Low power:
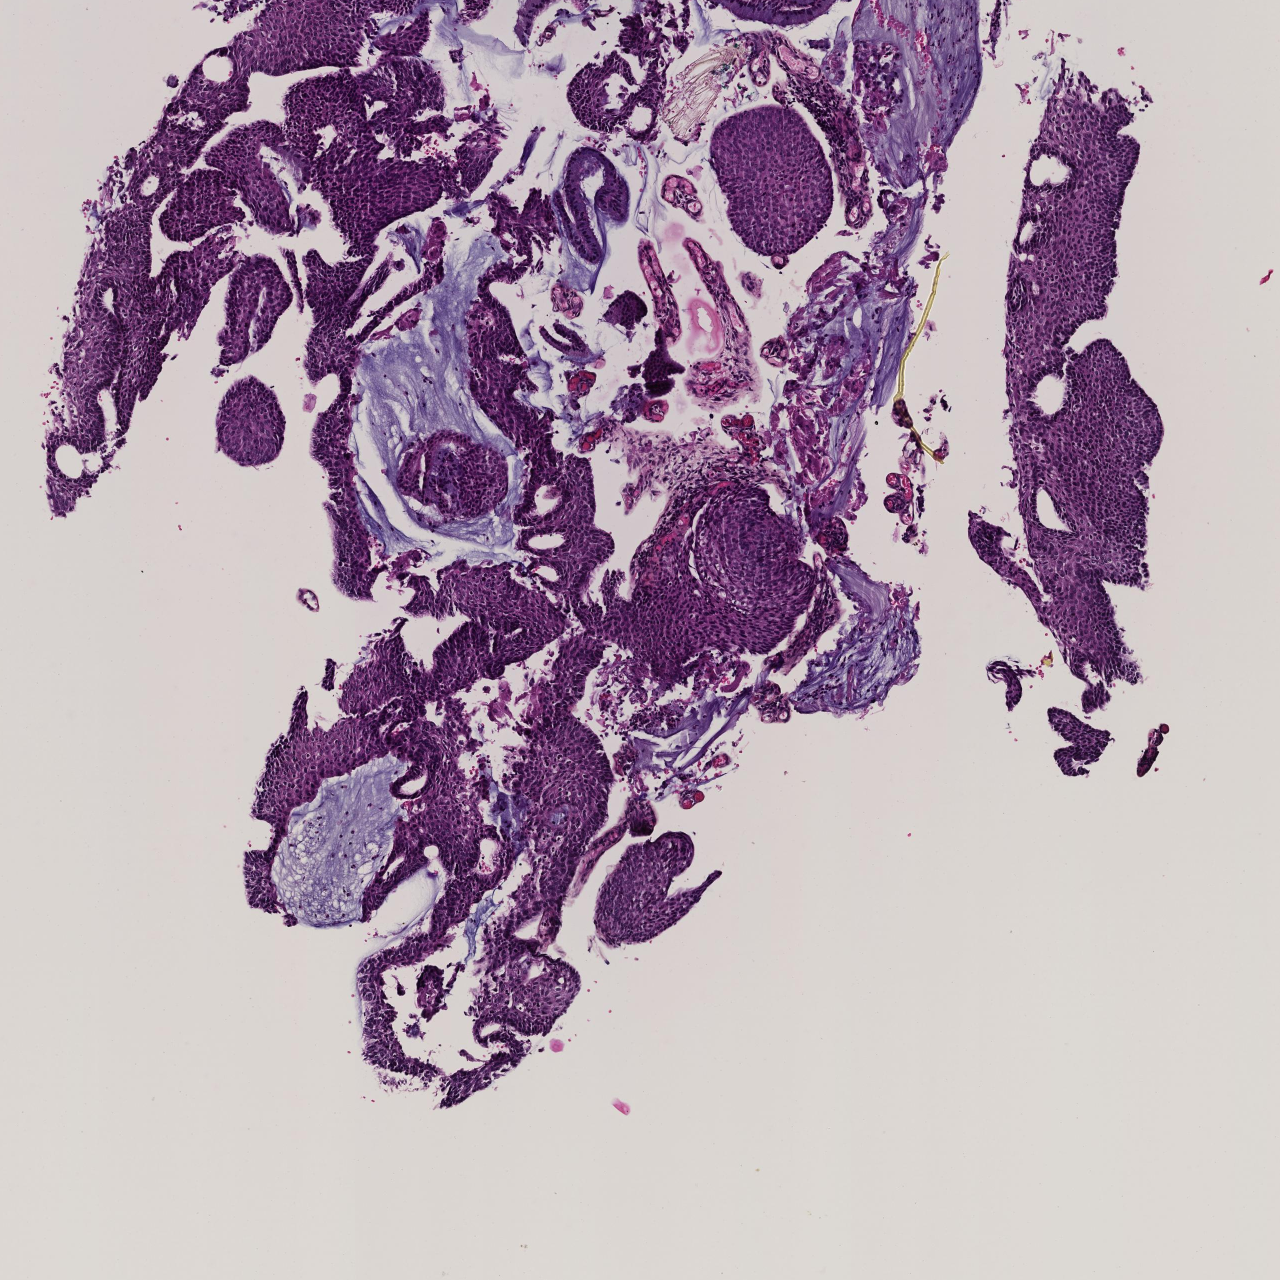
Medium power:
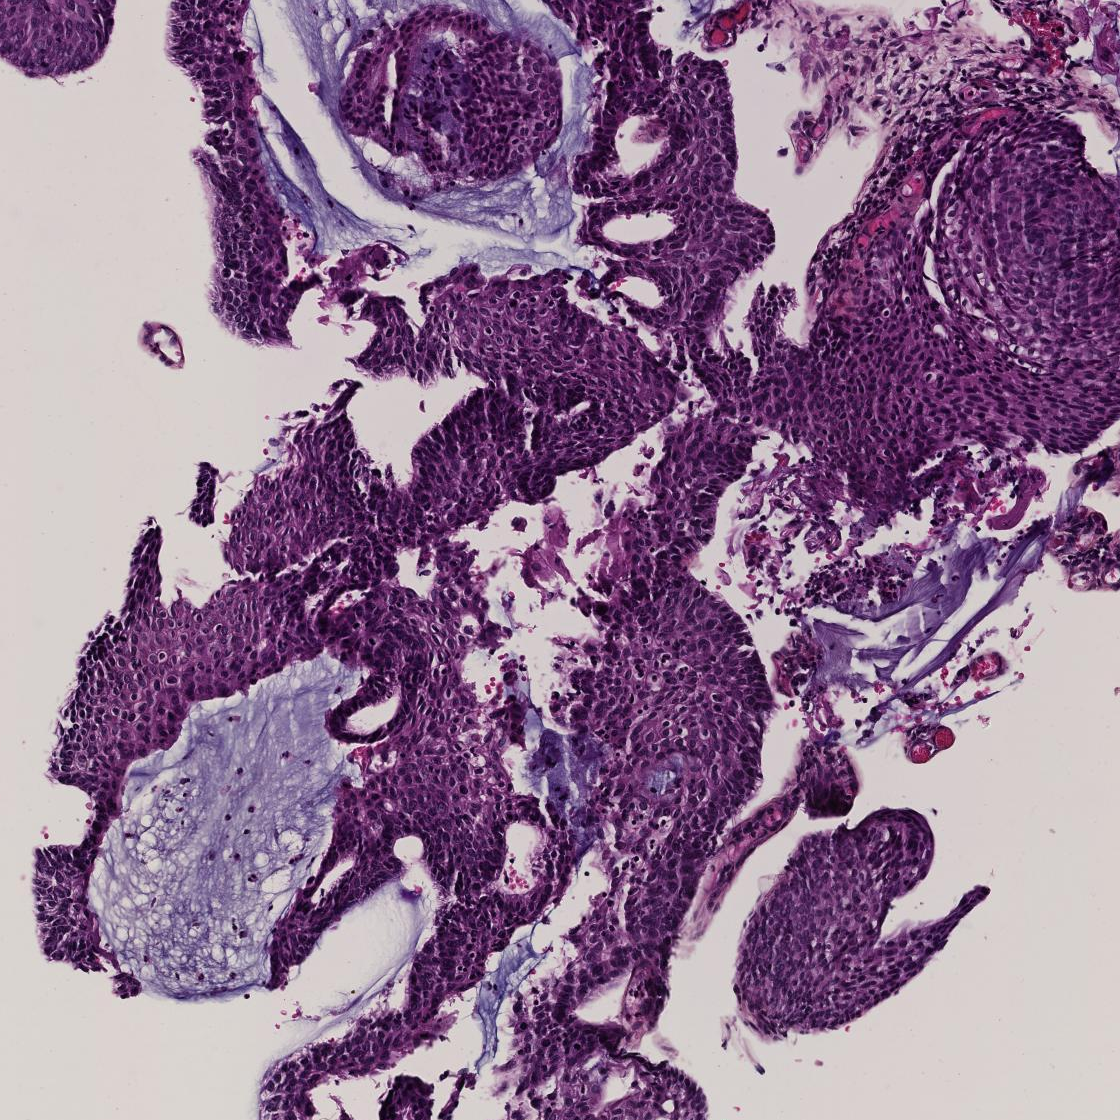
Biopsy of the uterine cervix.
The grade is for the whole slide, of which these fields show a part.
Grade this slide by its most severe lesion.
Most severe finding on the slide: high-grade squamous intraepithelial lesion.